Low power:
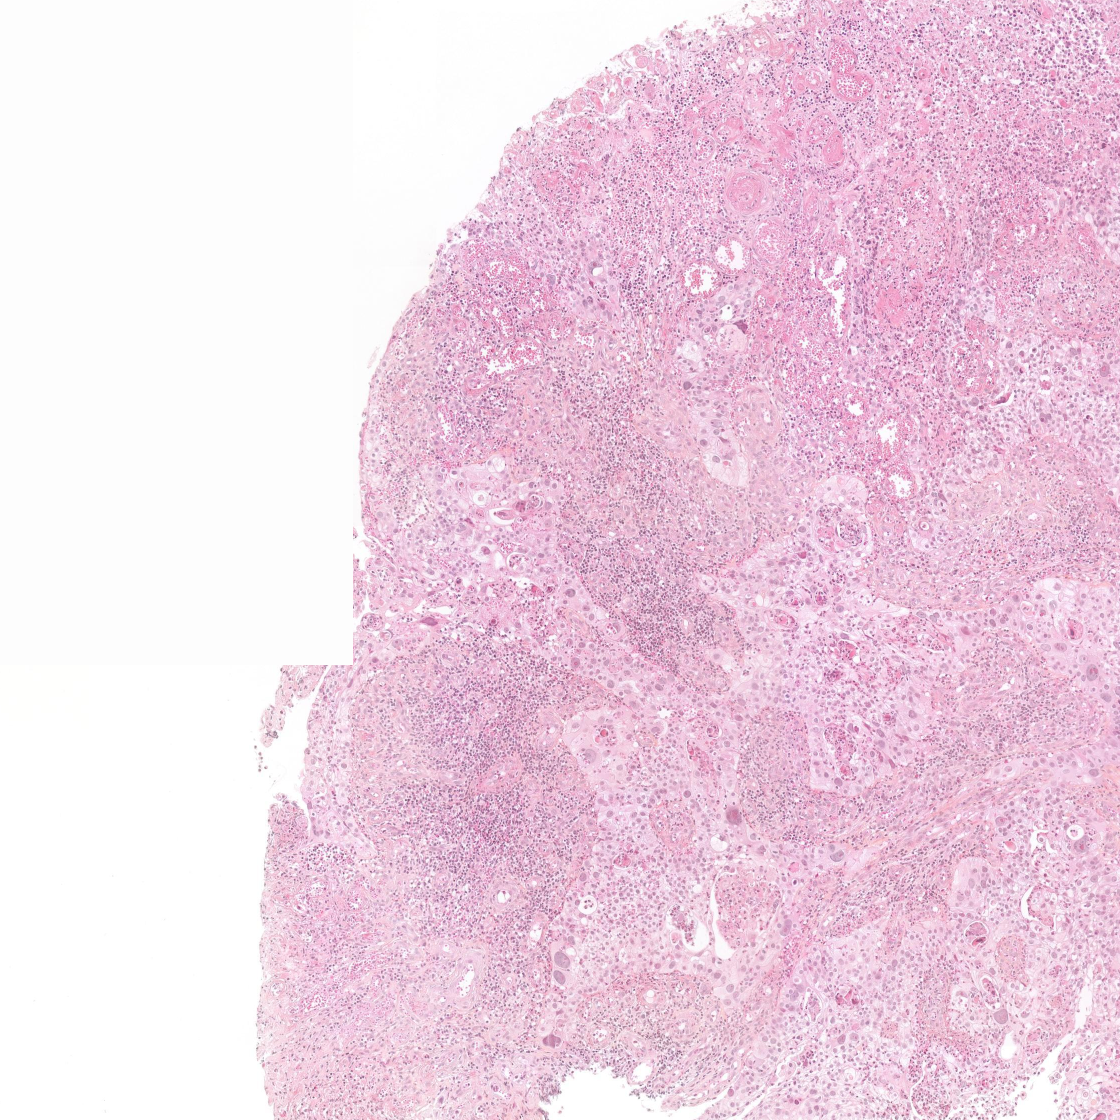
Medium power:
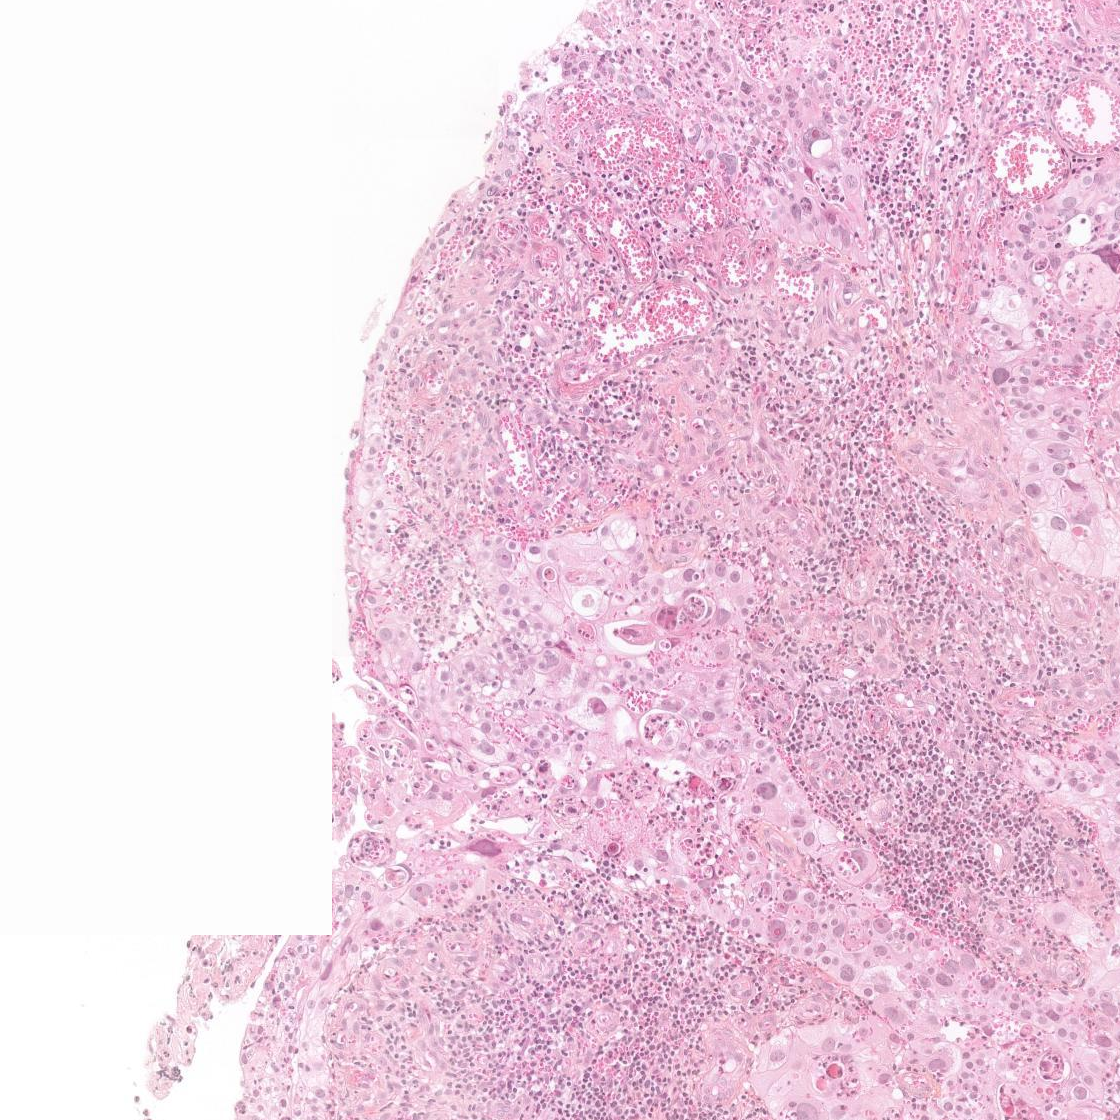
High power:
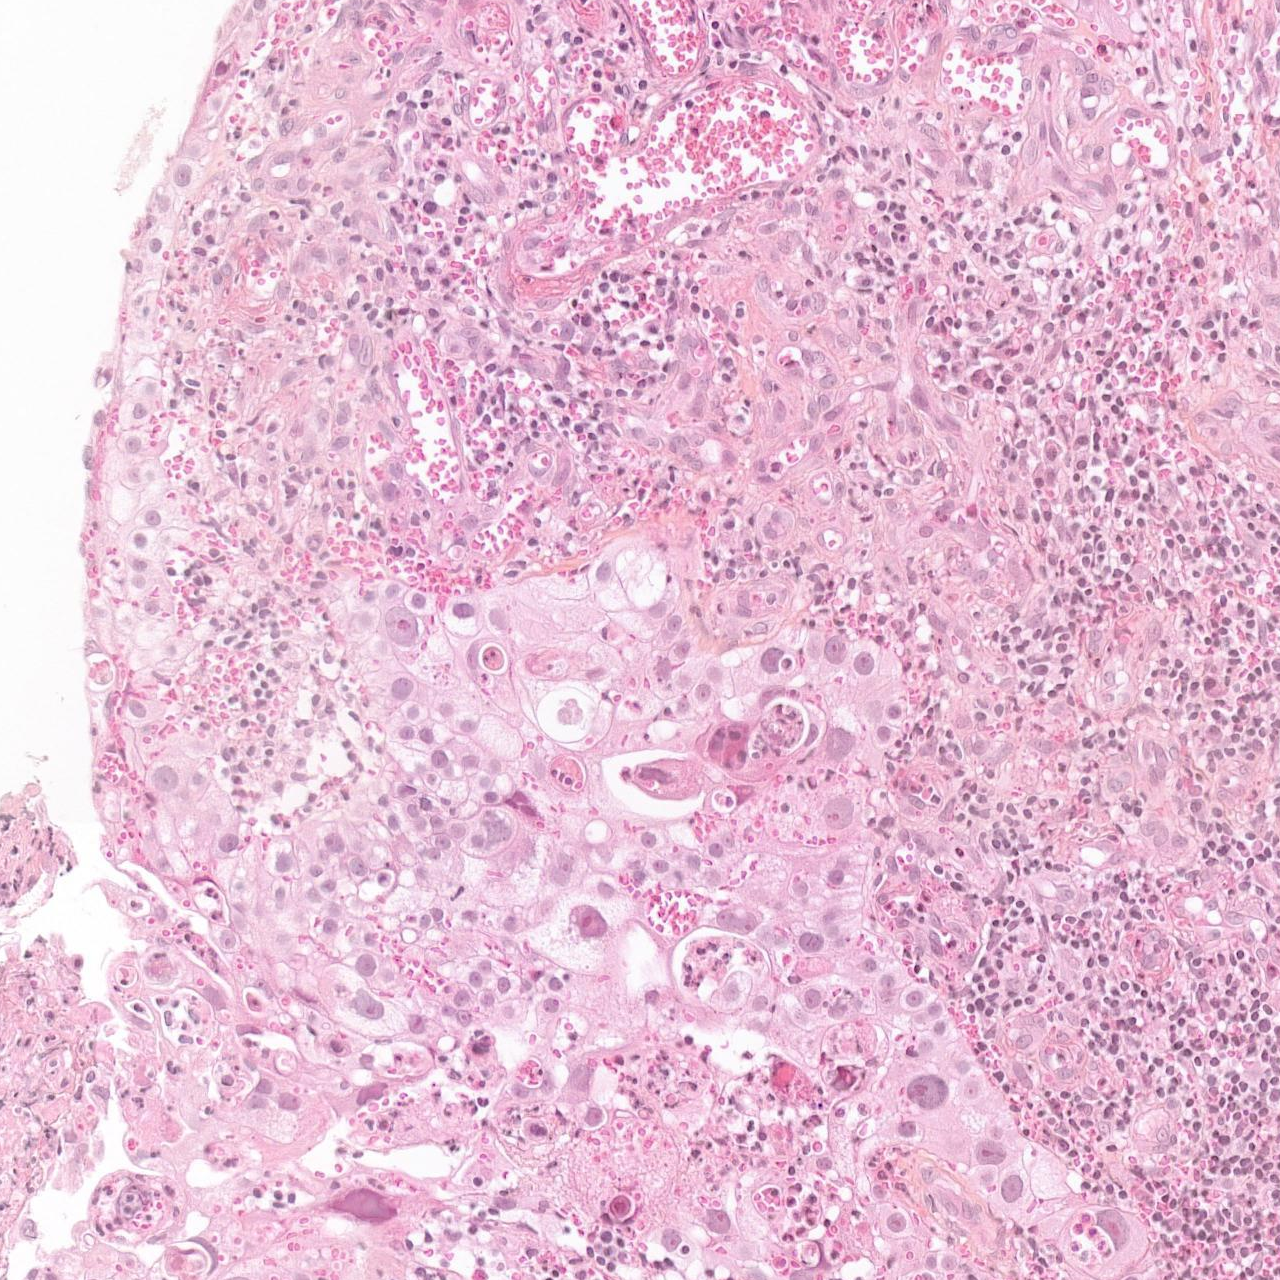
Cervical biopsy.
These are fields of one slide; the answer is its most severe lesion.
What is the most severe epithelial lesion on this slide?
Slide grade: invasive cancer (squamous carcinoma).